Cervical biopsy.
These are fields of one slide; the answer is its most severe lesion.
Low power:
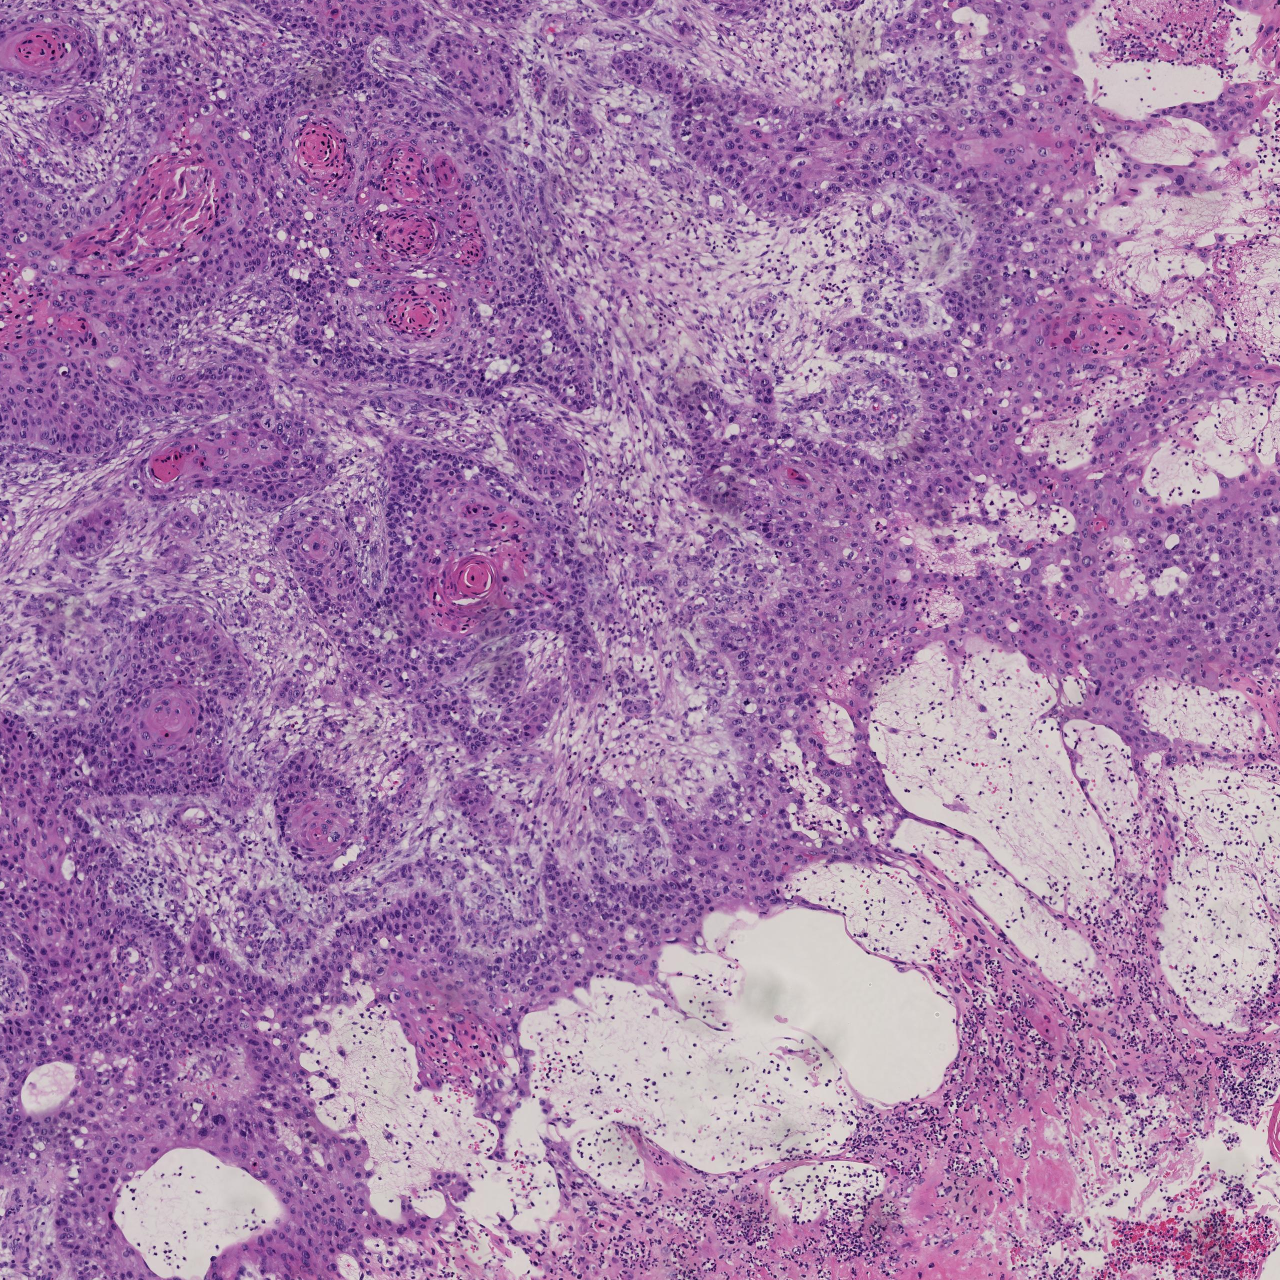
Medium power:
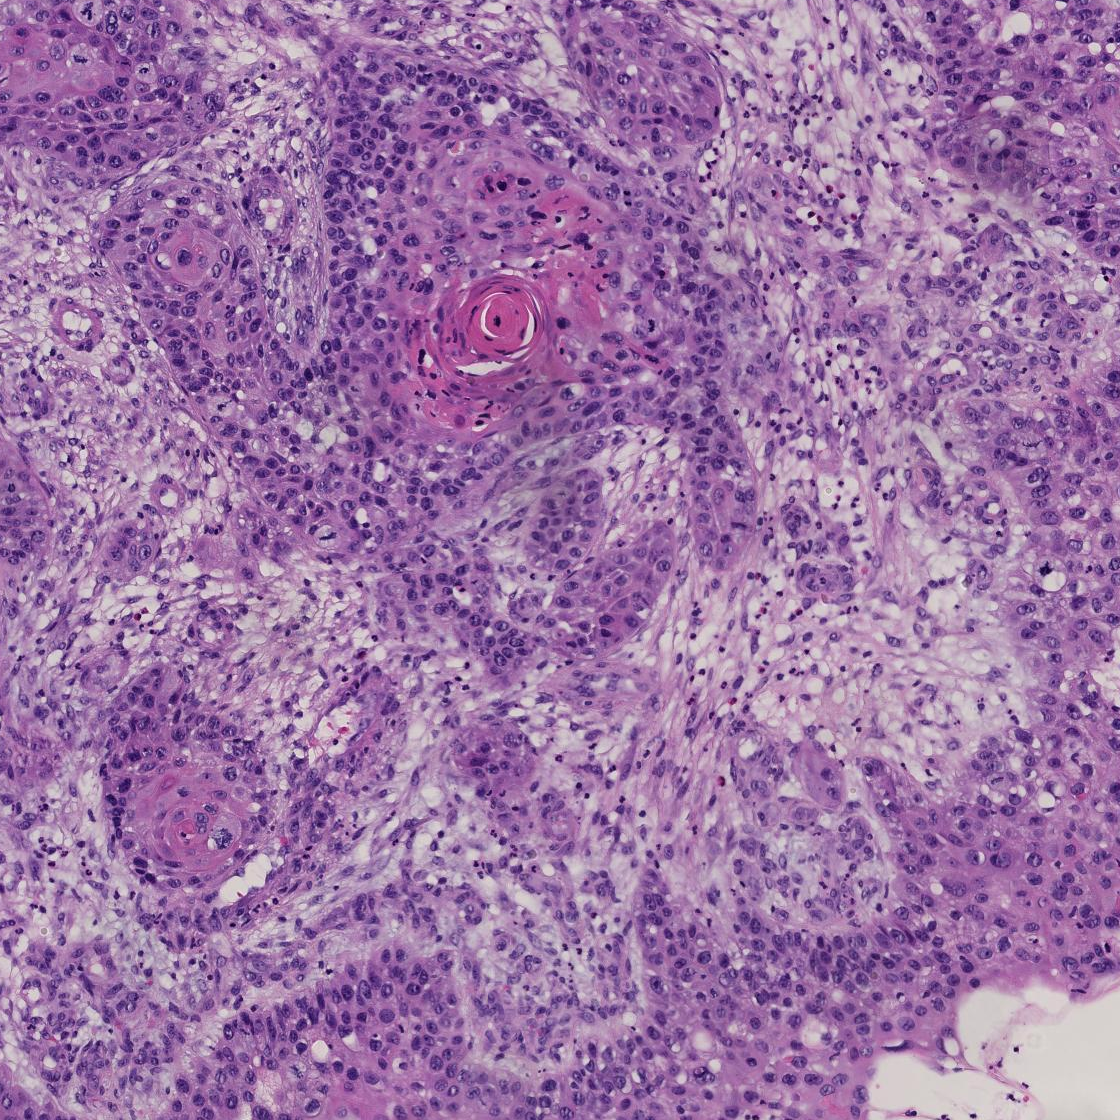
Most severe finding on the slide: invasive squamous carcinoma.